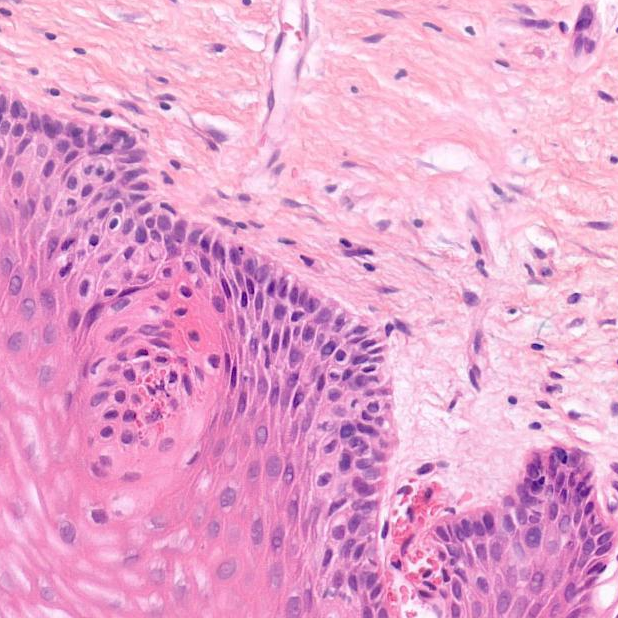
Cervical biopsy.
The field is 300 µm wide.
Benign.